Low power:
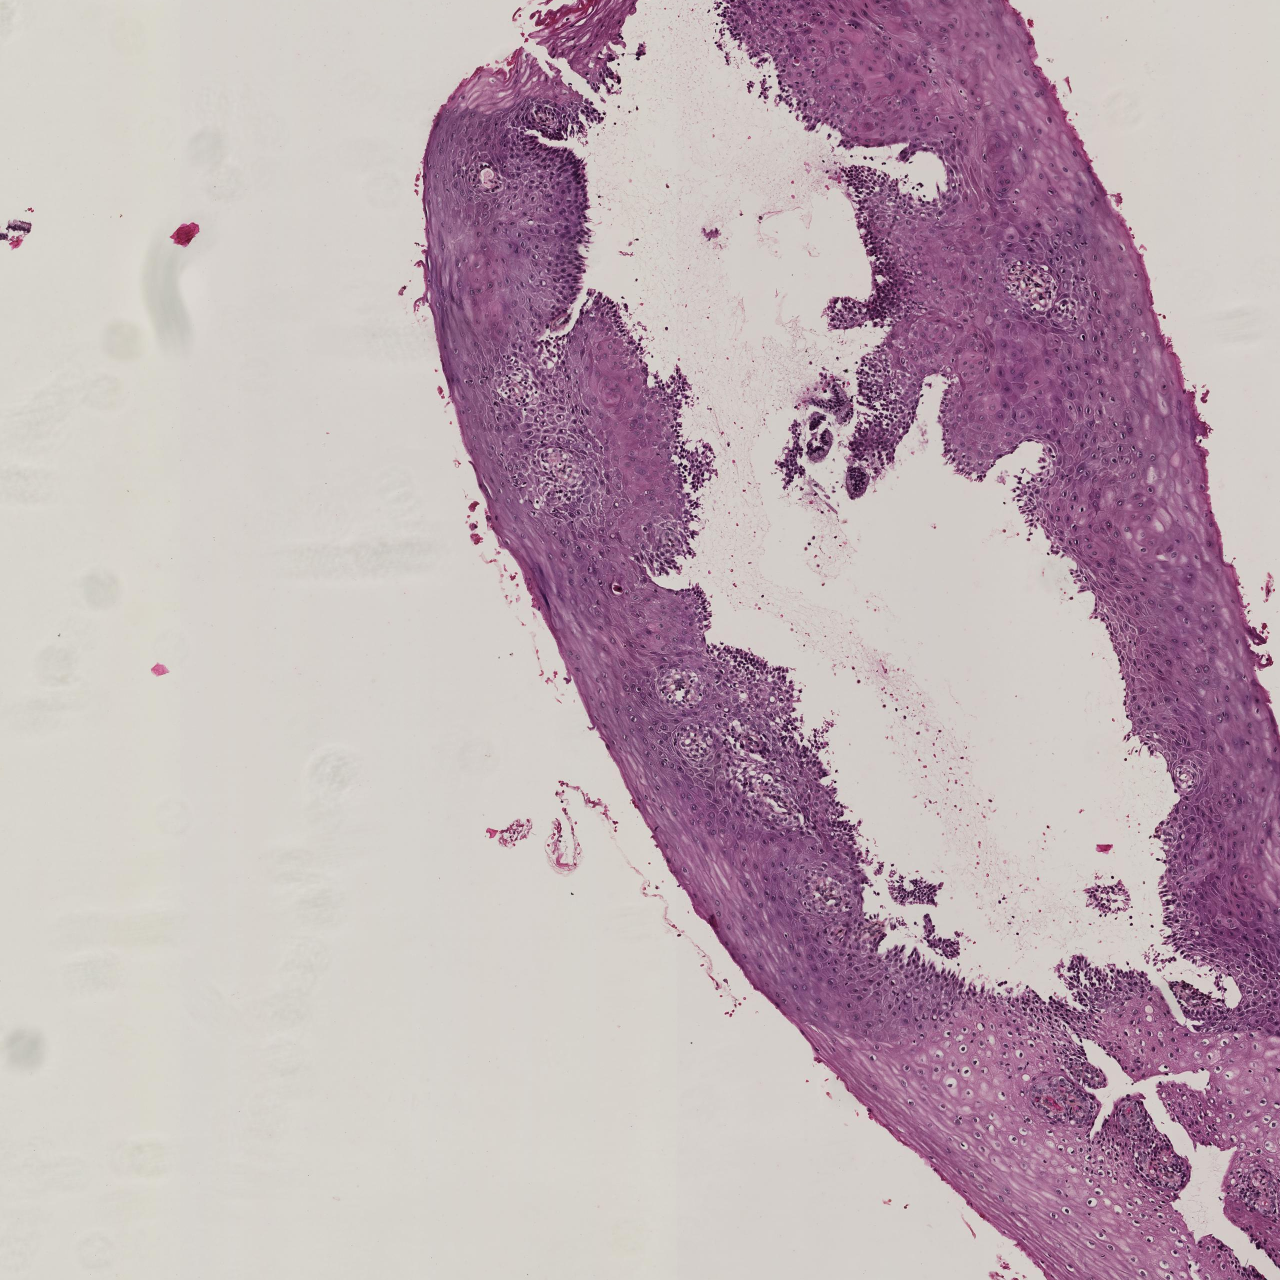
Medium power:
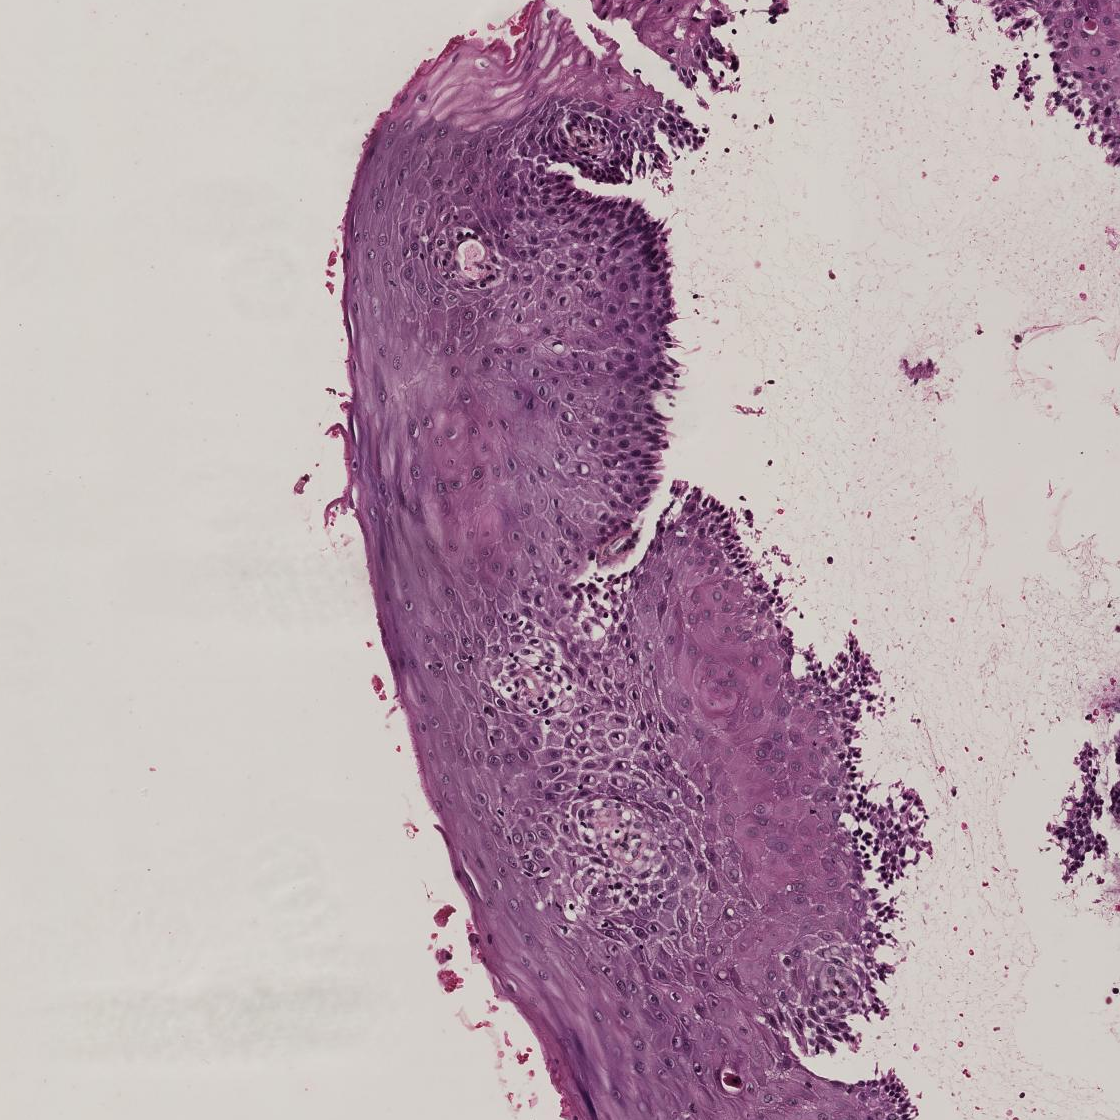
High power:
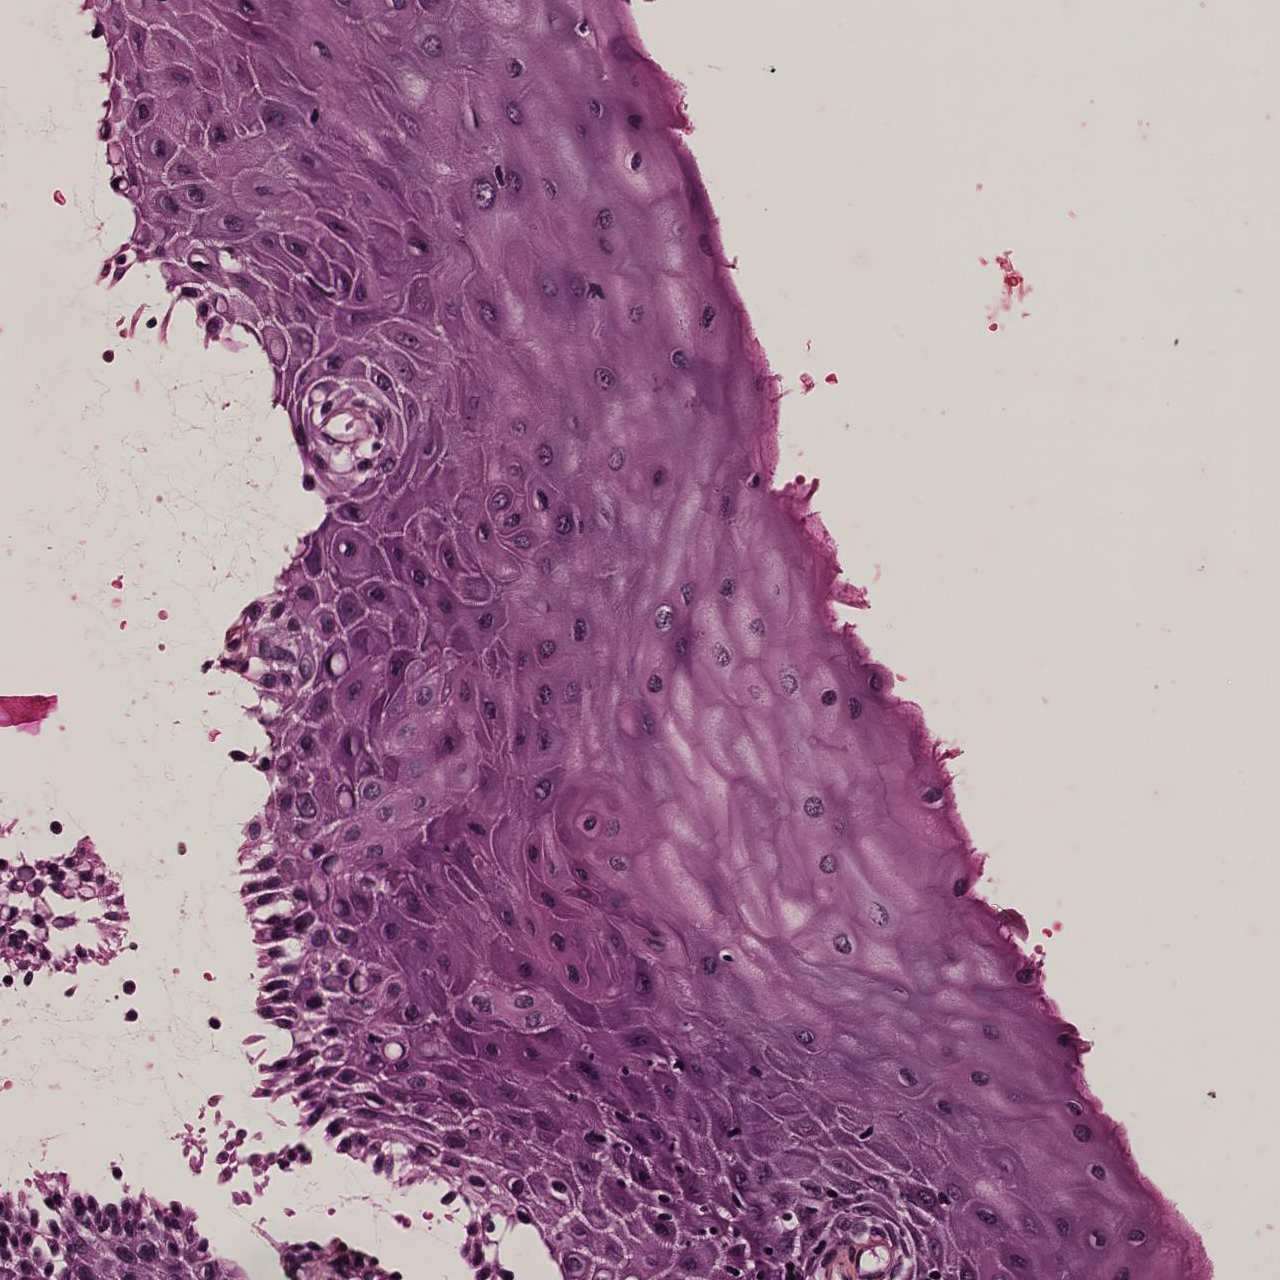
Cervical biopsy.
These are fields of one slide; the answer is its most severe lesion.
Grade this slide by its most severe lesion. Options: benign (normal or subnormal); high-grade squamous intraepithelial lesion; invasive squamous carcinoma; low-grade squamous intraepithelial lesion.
Benign (normal or subnormal).